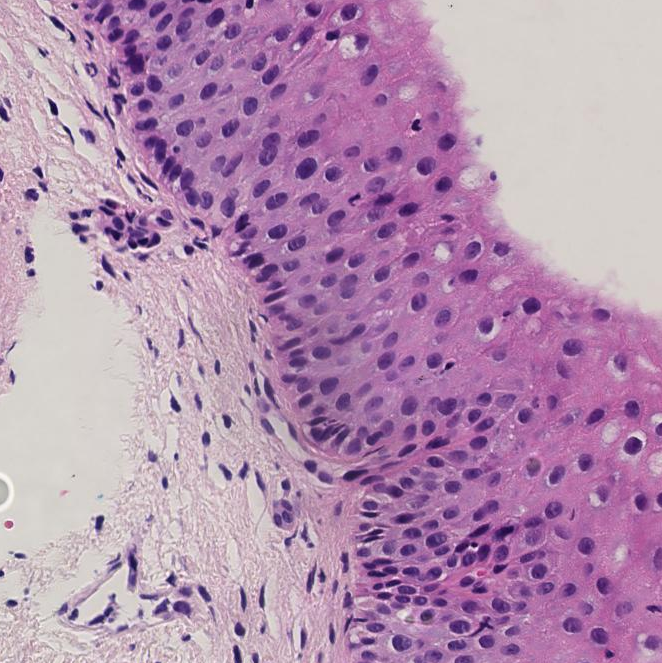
Biopsy of the uterine cervix.
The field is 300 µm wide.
Benign.